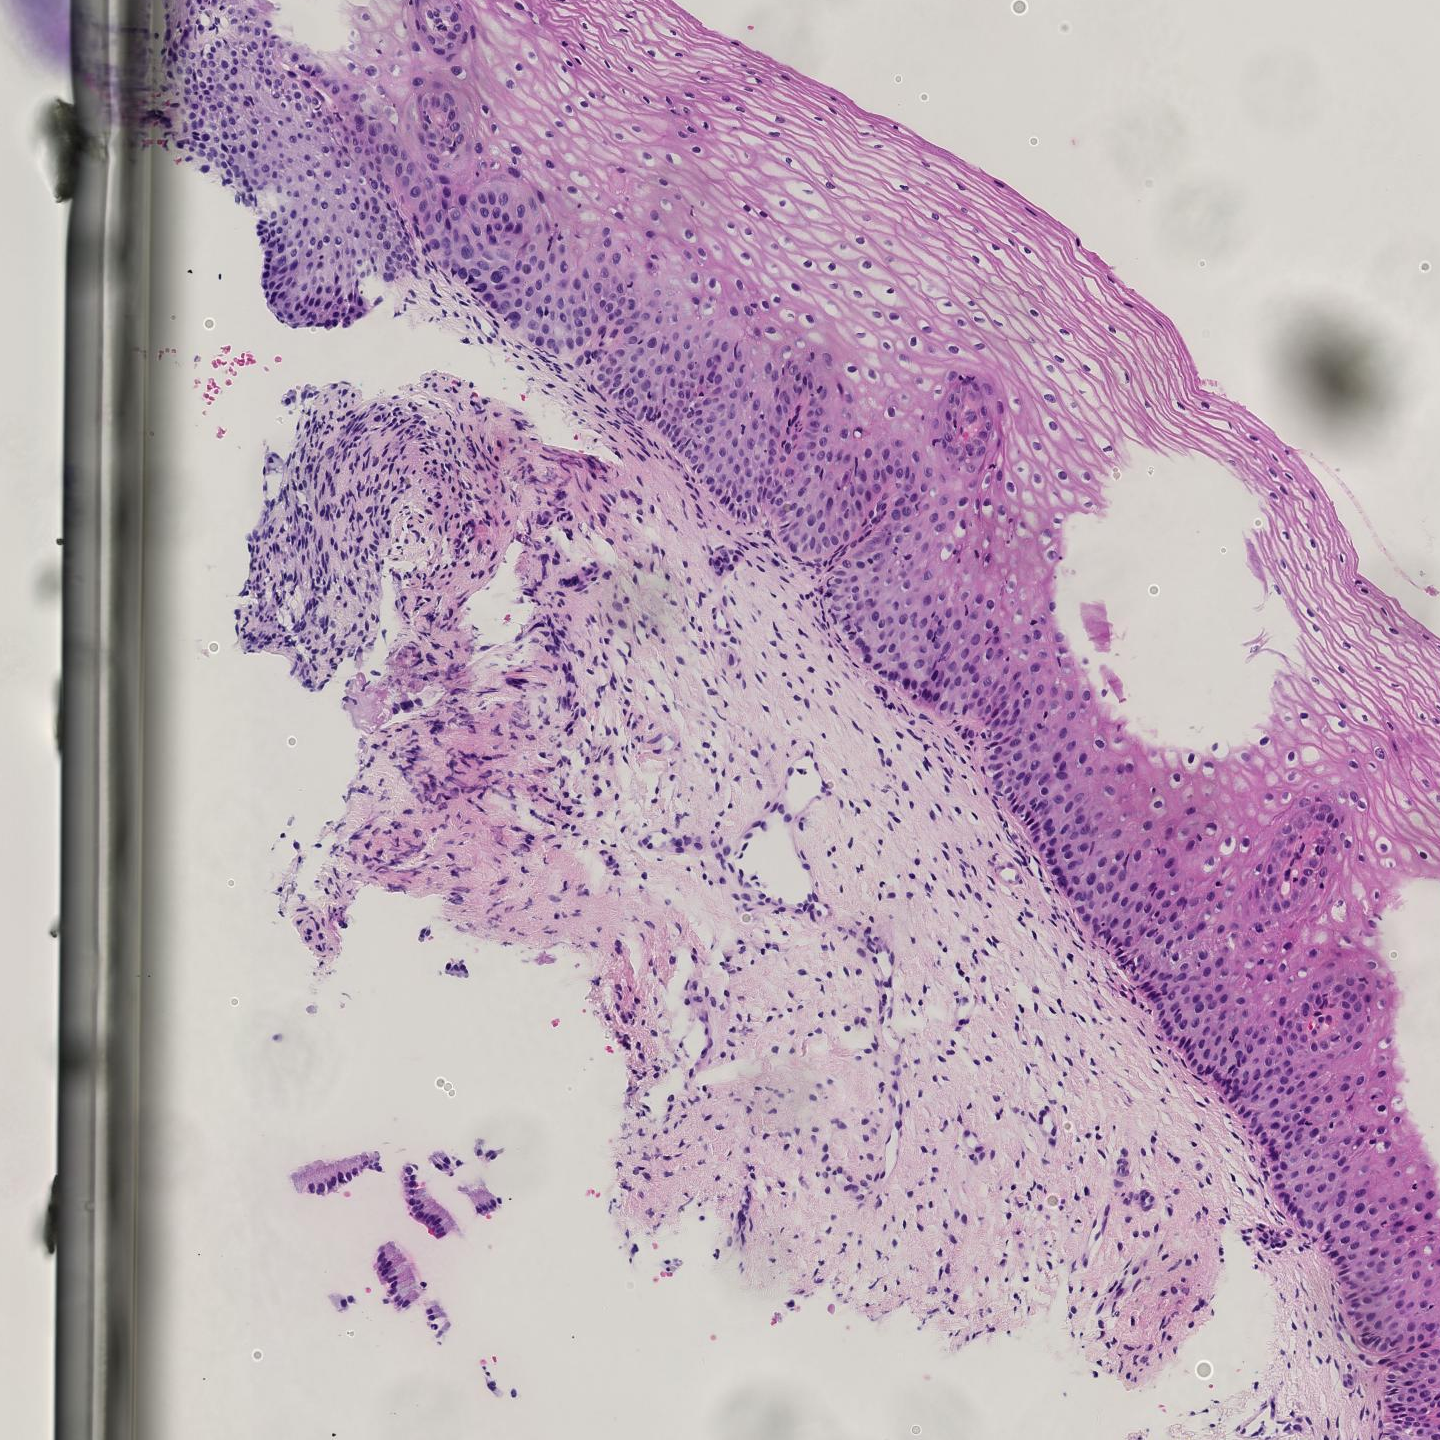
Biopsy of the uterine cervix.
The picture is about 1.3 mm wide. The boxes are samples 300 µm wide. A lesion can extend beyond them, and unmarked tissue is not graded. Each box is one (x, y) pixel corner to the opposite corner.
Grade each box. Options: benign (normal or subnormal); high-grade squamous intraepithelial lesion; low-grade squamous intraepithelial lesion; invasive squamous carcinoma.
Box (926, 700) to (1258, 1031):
Benign (normal or subnormal).
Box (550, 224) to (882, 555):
Benign (normal or subnormal).
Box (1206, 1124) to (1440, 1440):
Benign (normal or subnormal).